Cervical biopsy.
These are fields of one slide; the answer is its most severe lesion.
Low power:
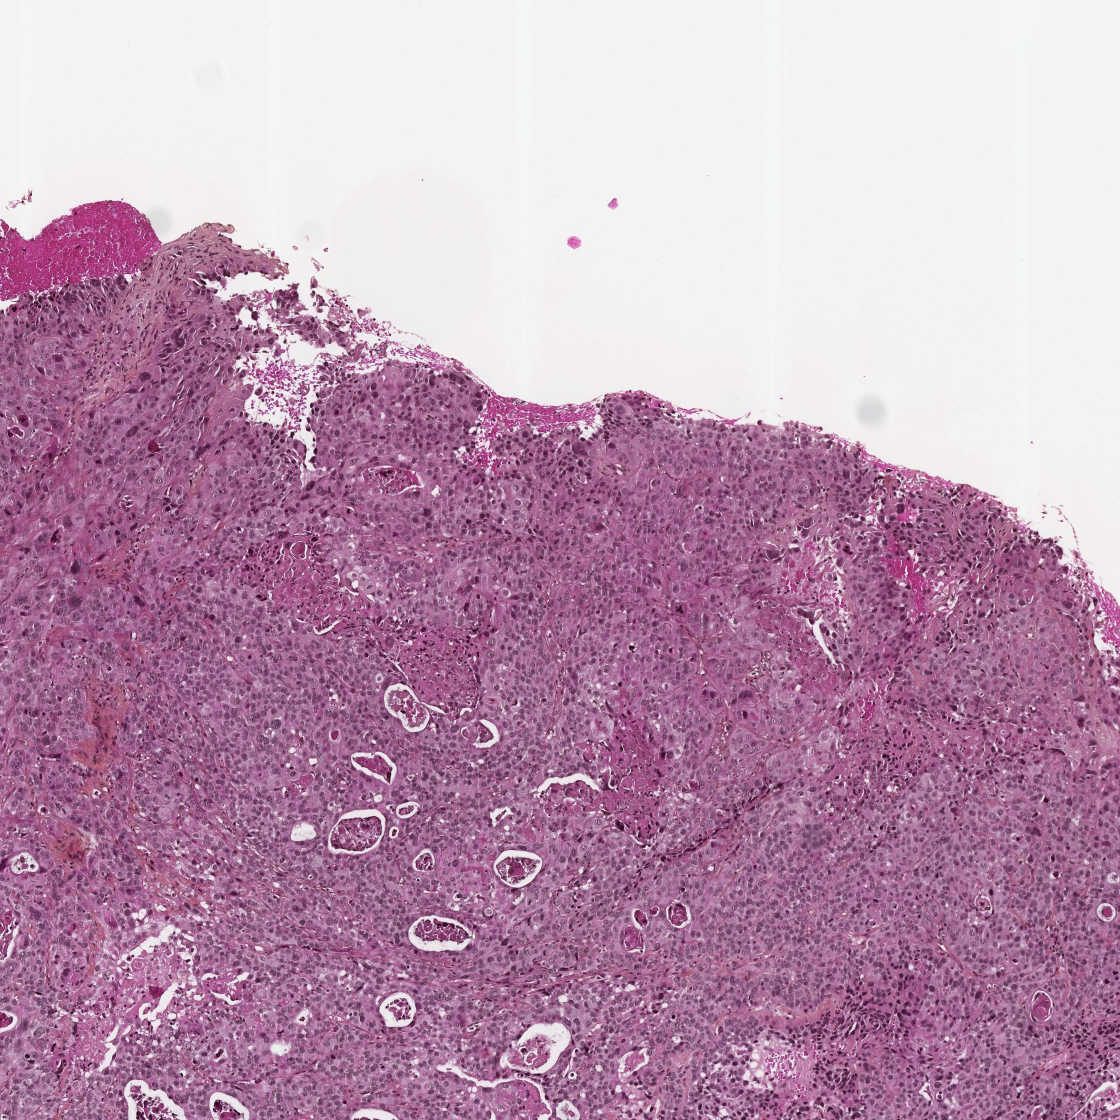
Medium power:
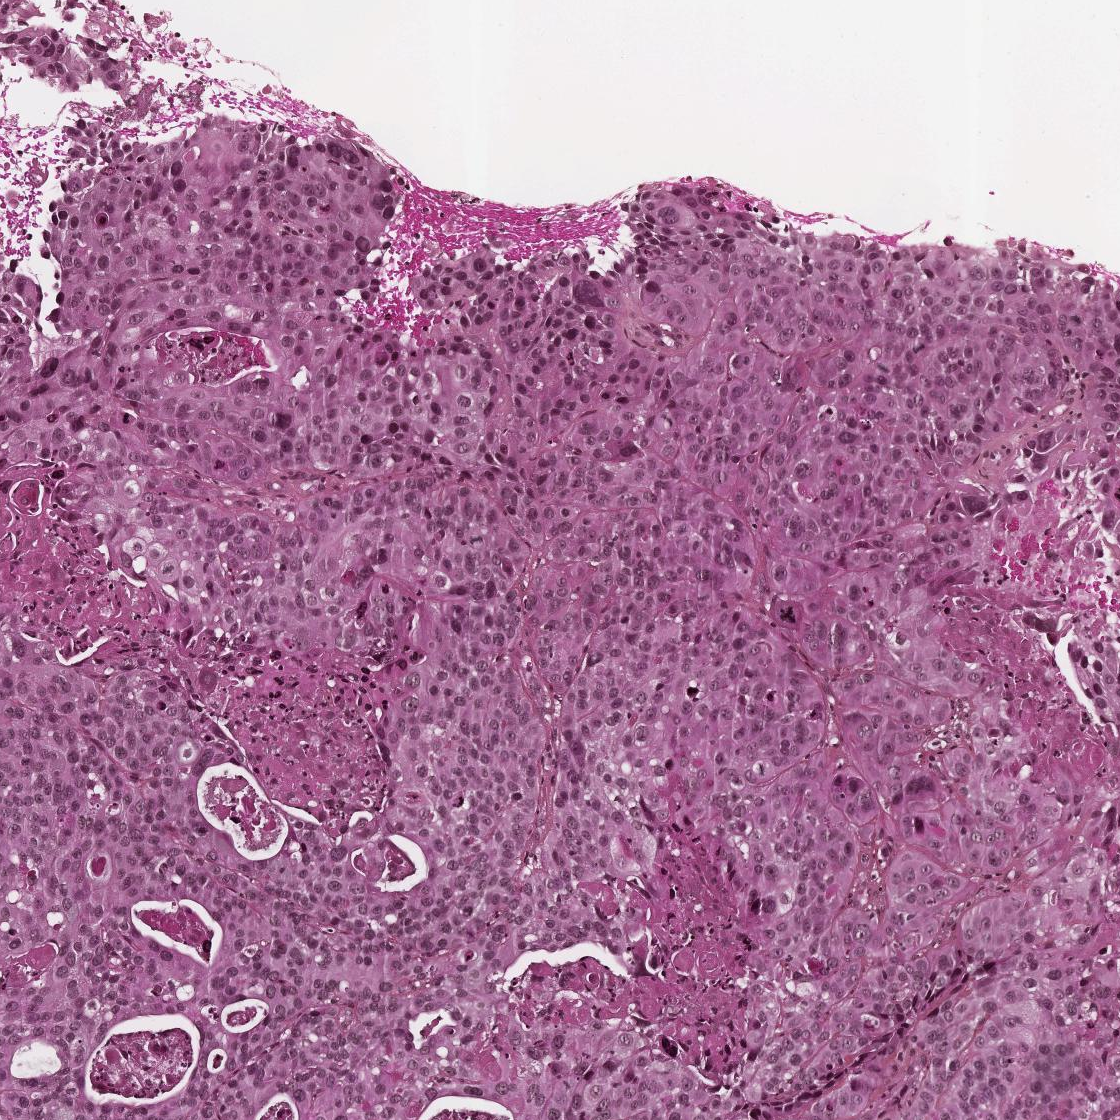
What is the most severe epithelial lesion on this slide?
Invasive cancer (squamous carcinoma).